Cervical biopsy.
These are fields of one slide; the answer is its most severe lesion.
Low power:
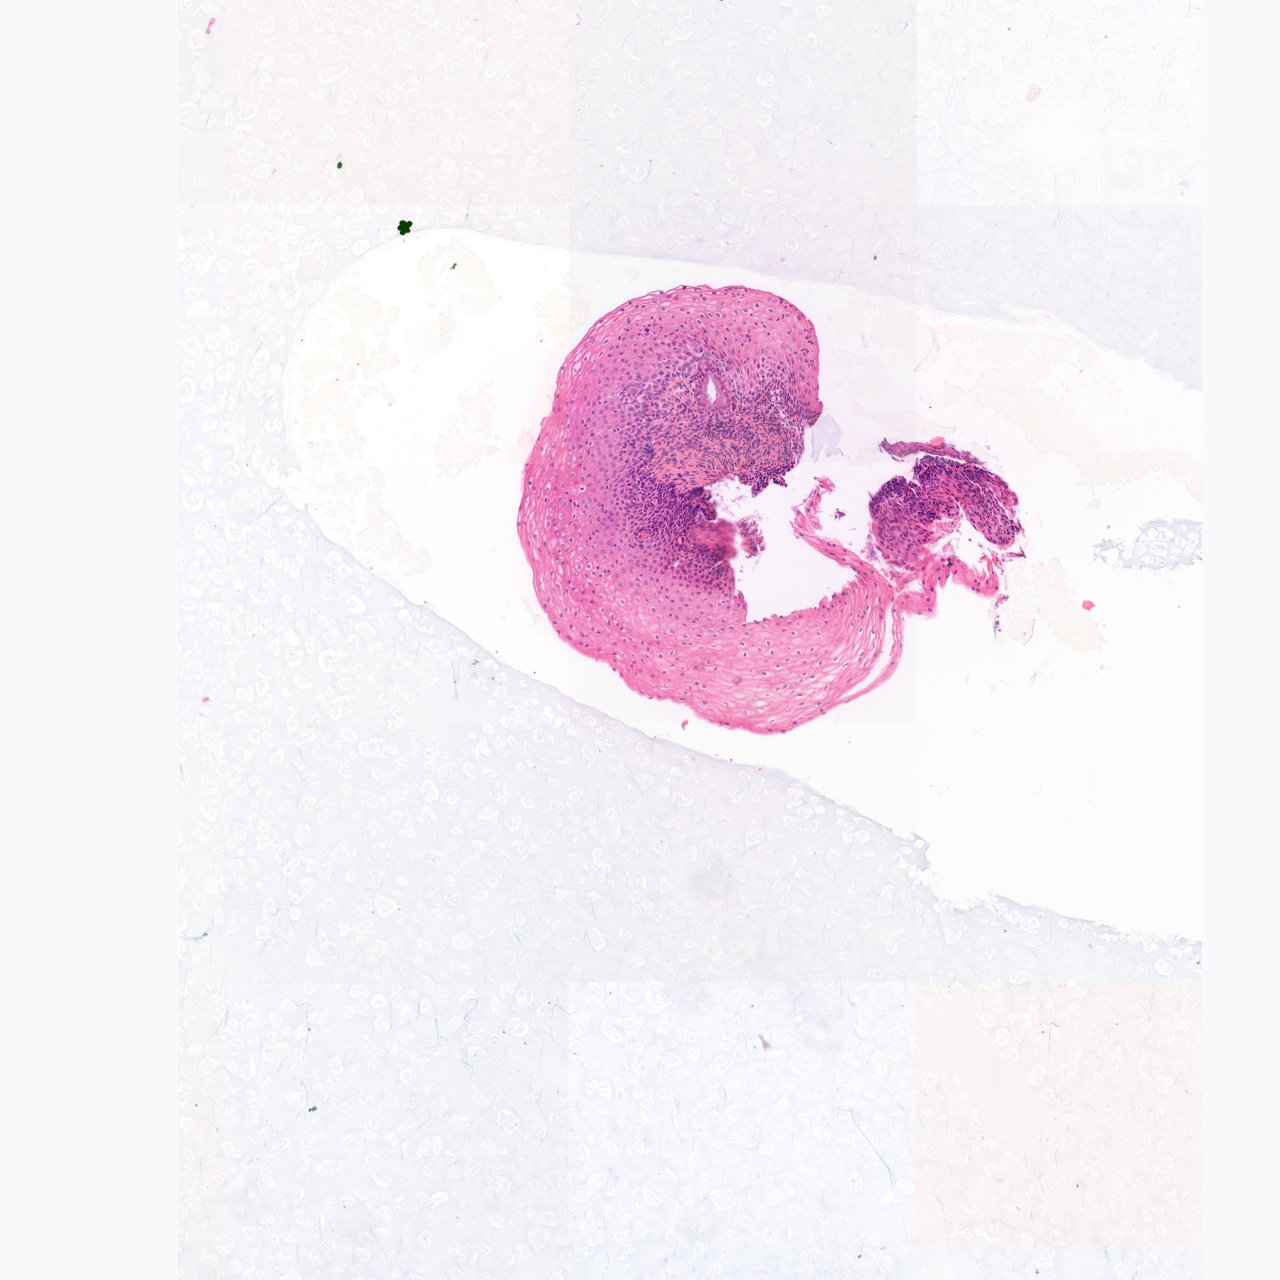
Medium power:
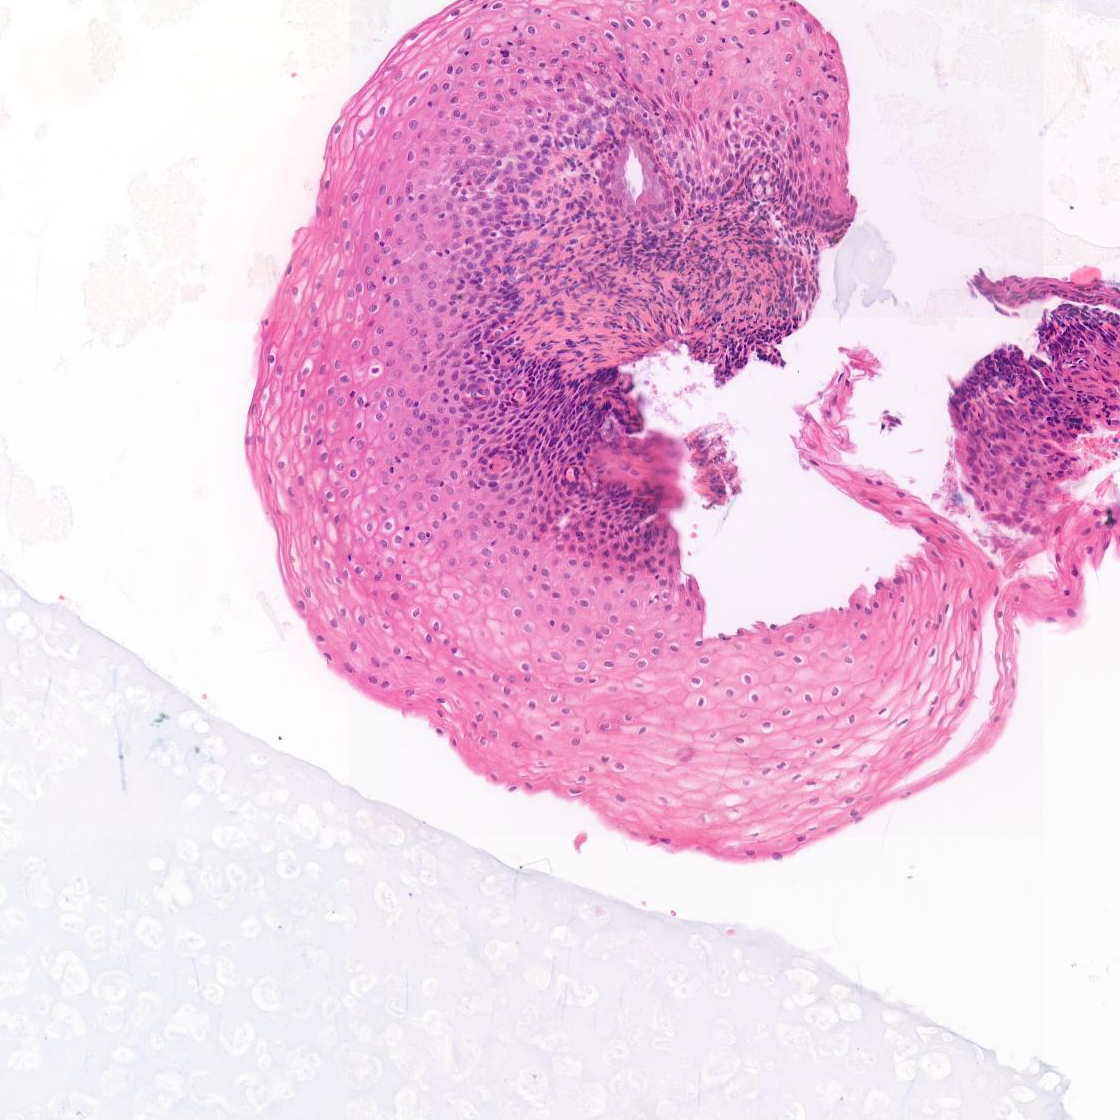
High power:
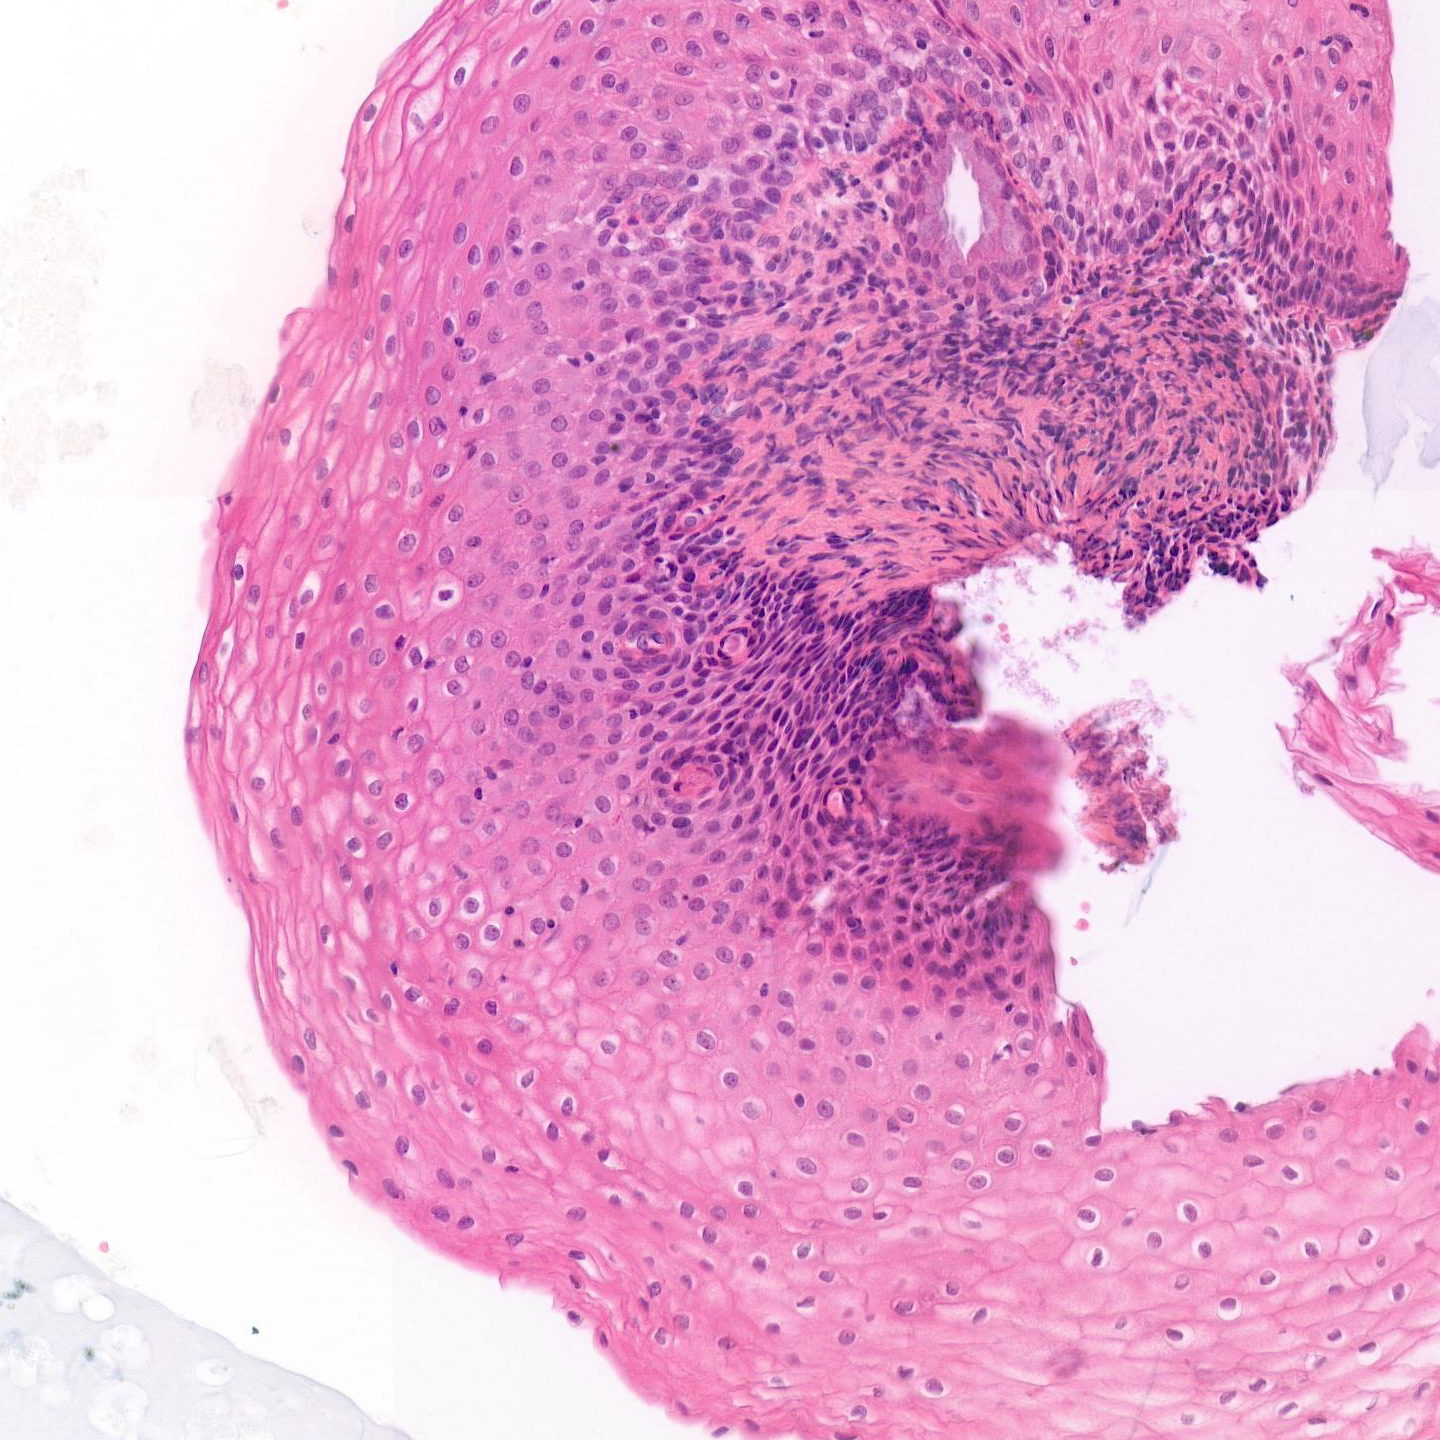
Slide grade: benign.